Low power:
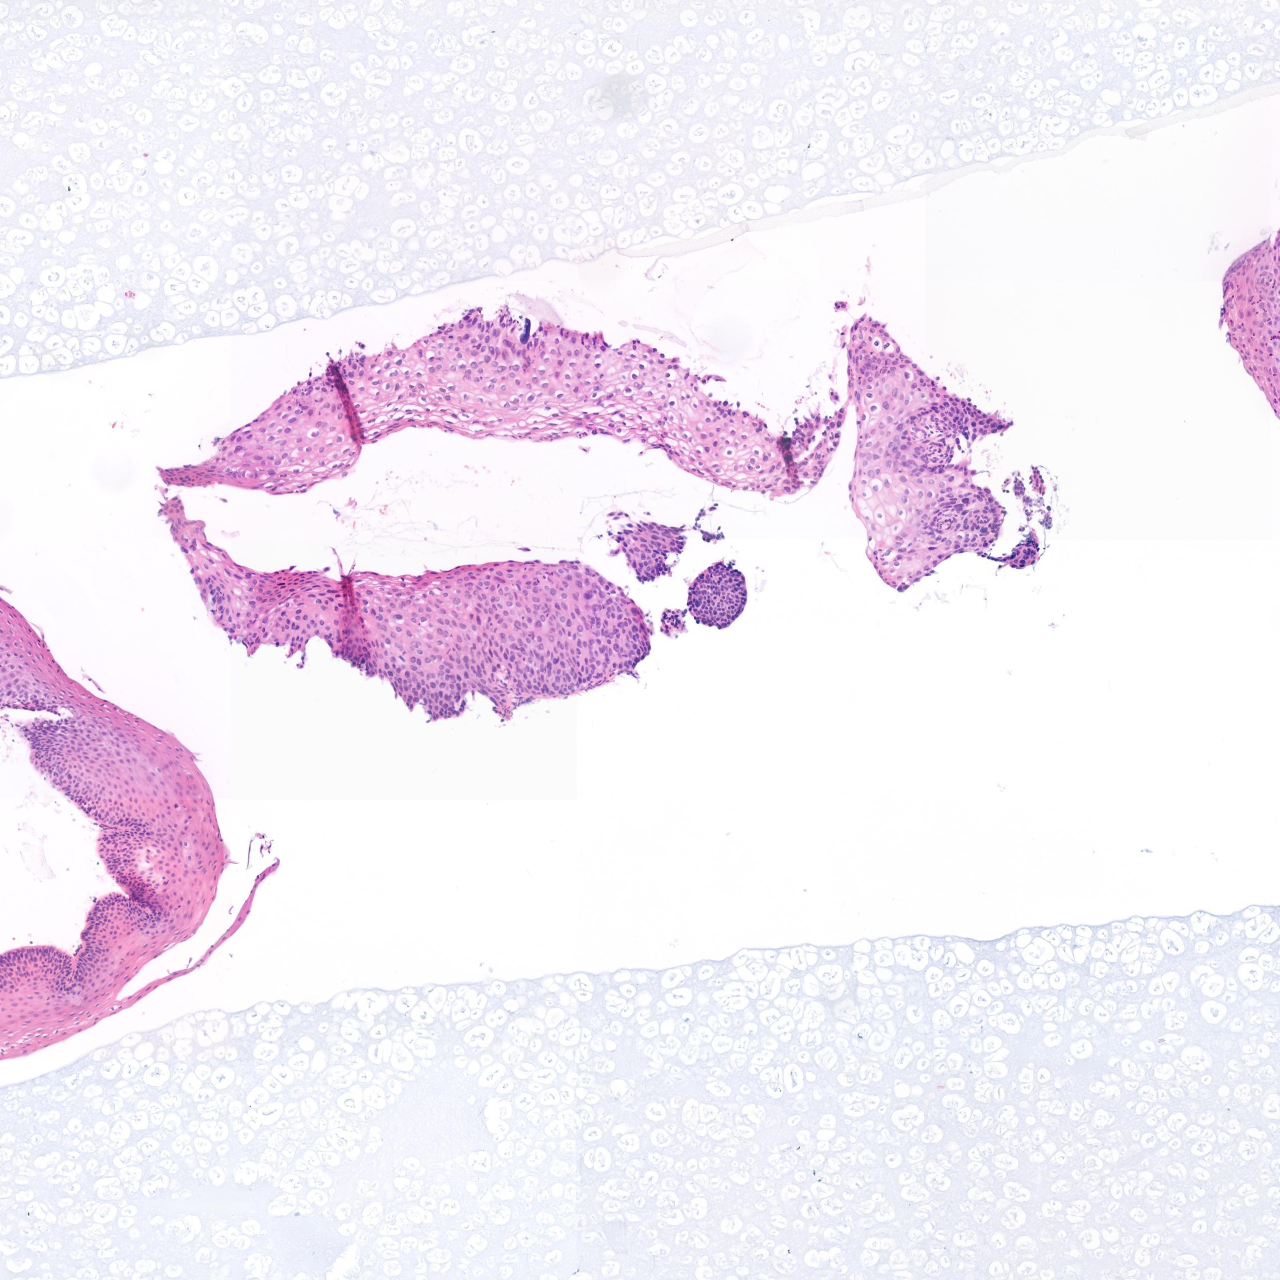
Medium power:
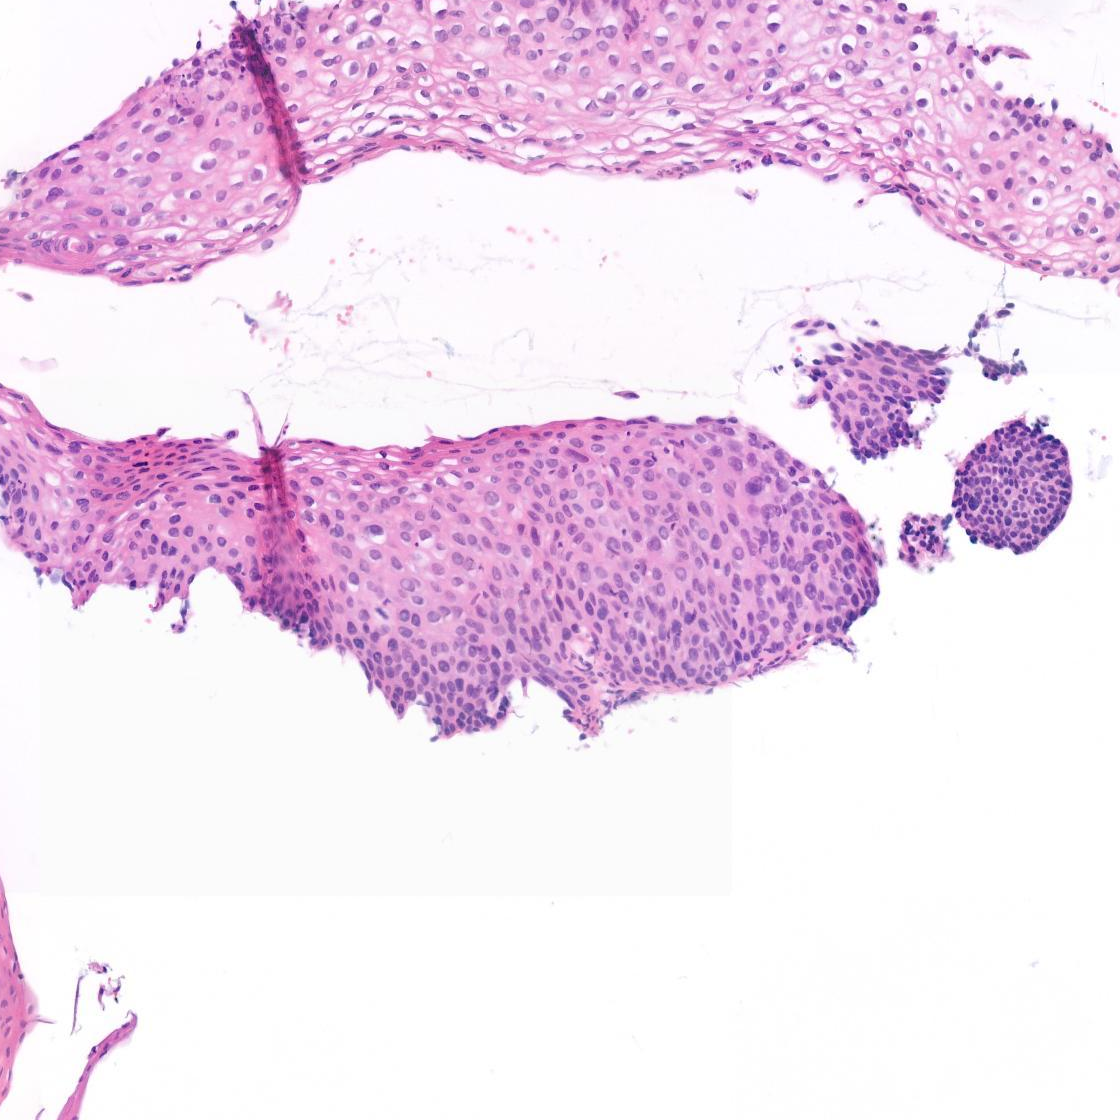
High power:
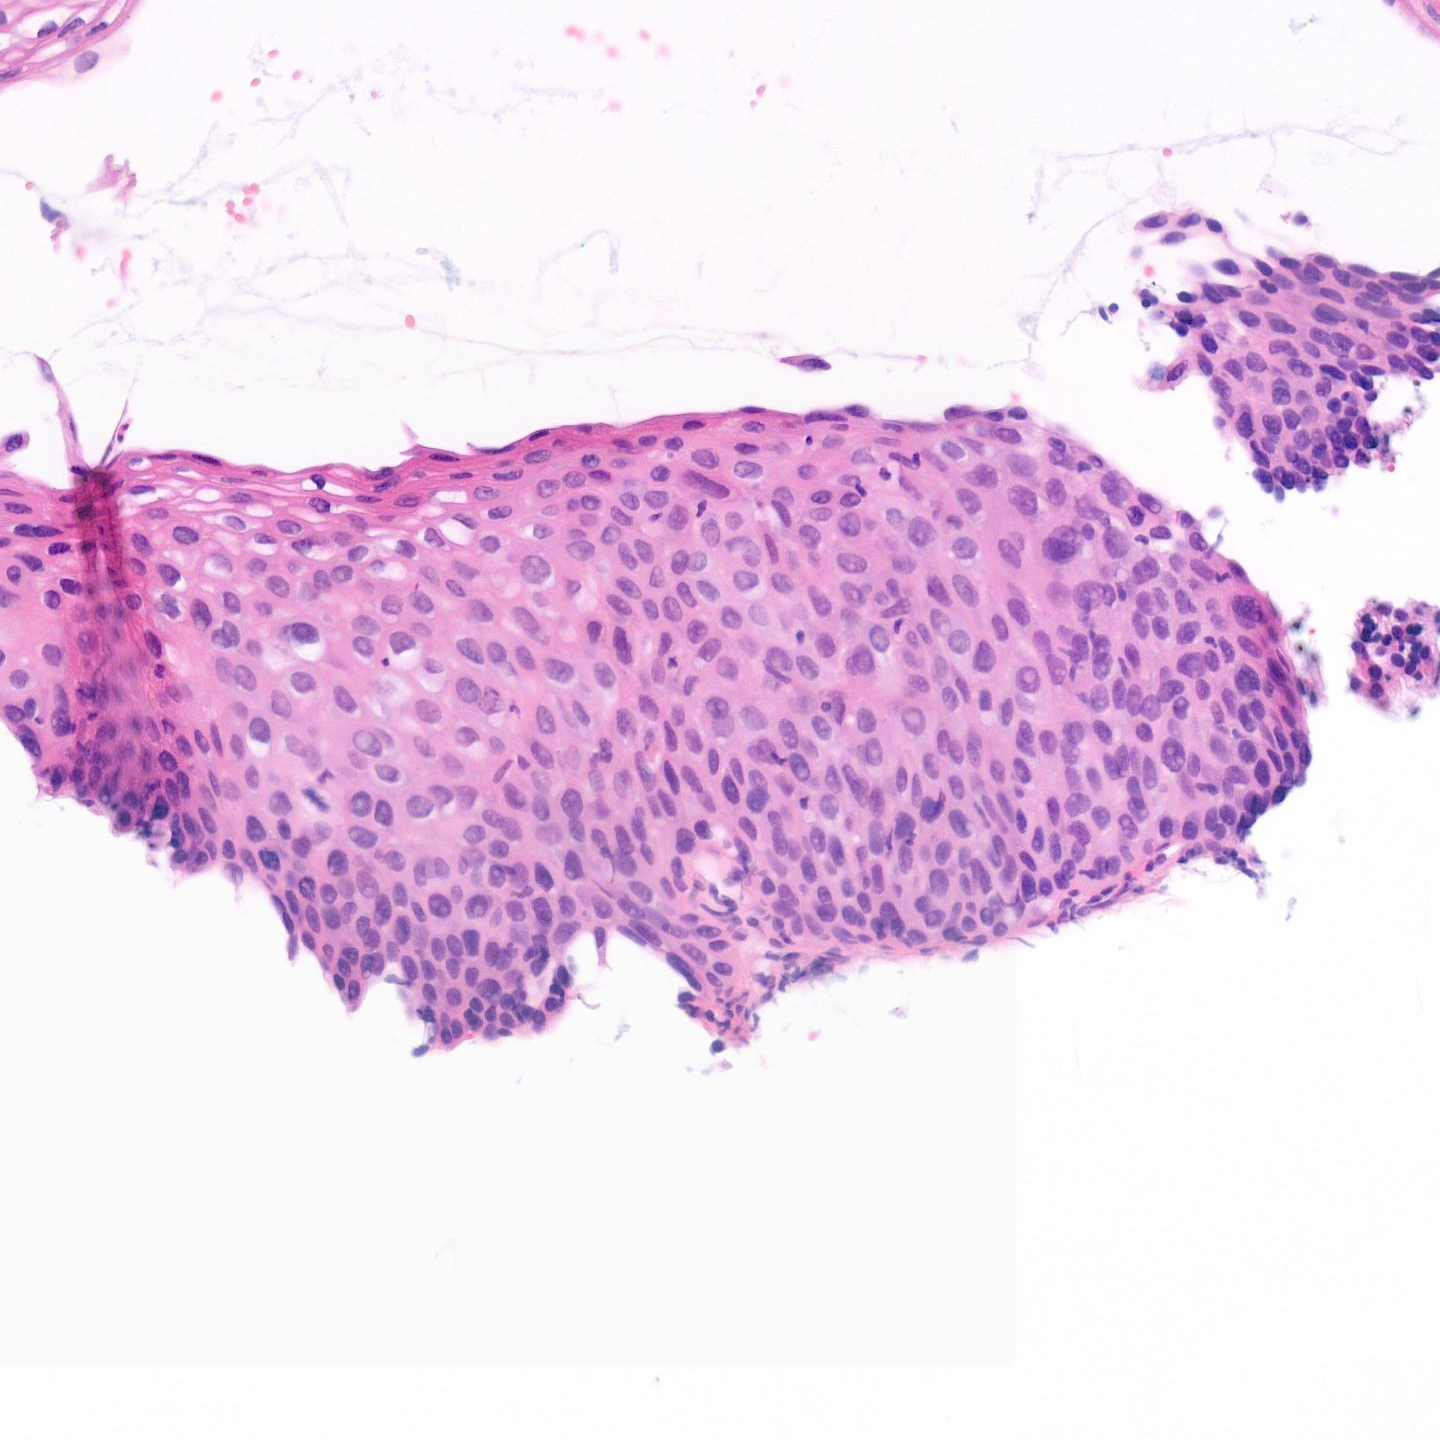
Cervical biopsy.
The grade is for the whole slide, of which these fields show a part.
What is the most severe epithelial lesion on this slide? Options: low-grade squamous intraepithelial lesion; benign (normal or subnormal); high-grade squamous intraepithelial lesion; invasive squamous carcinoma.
High-grade squamous intraepithelial lesion.